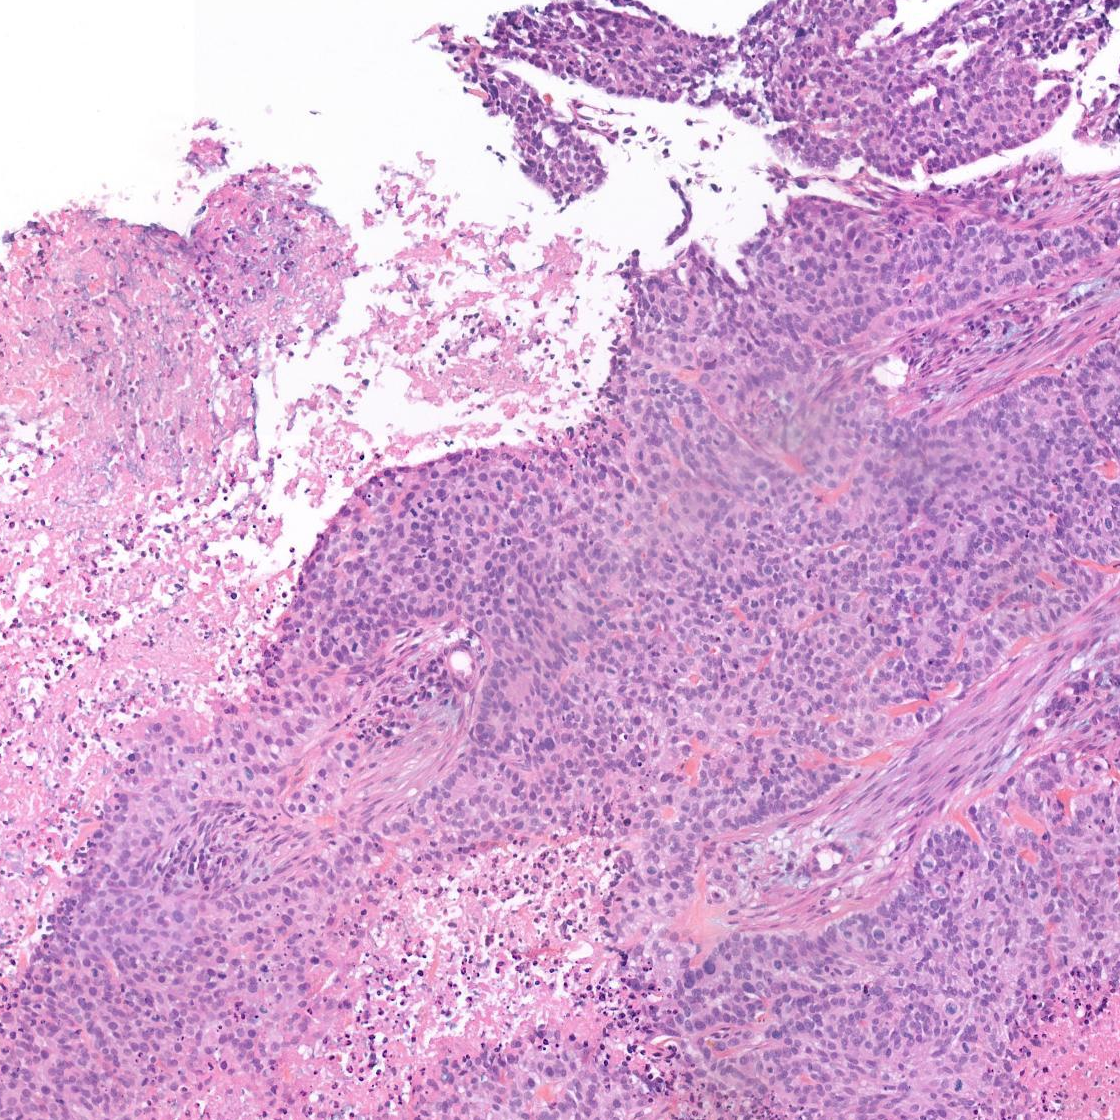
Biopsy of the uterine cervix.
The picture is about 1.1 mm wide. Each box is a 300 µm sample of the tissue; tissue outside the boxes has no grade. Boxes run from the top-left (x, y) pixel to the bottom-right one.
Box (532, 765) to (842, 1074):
Invasive cancer (squamous carcinoma).